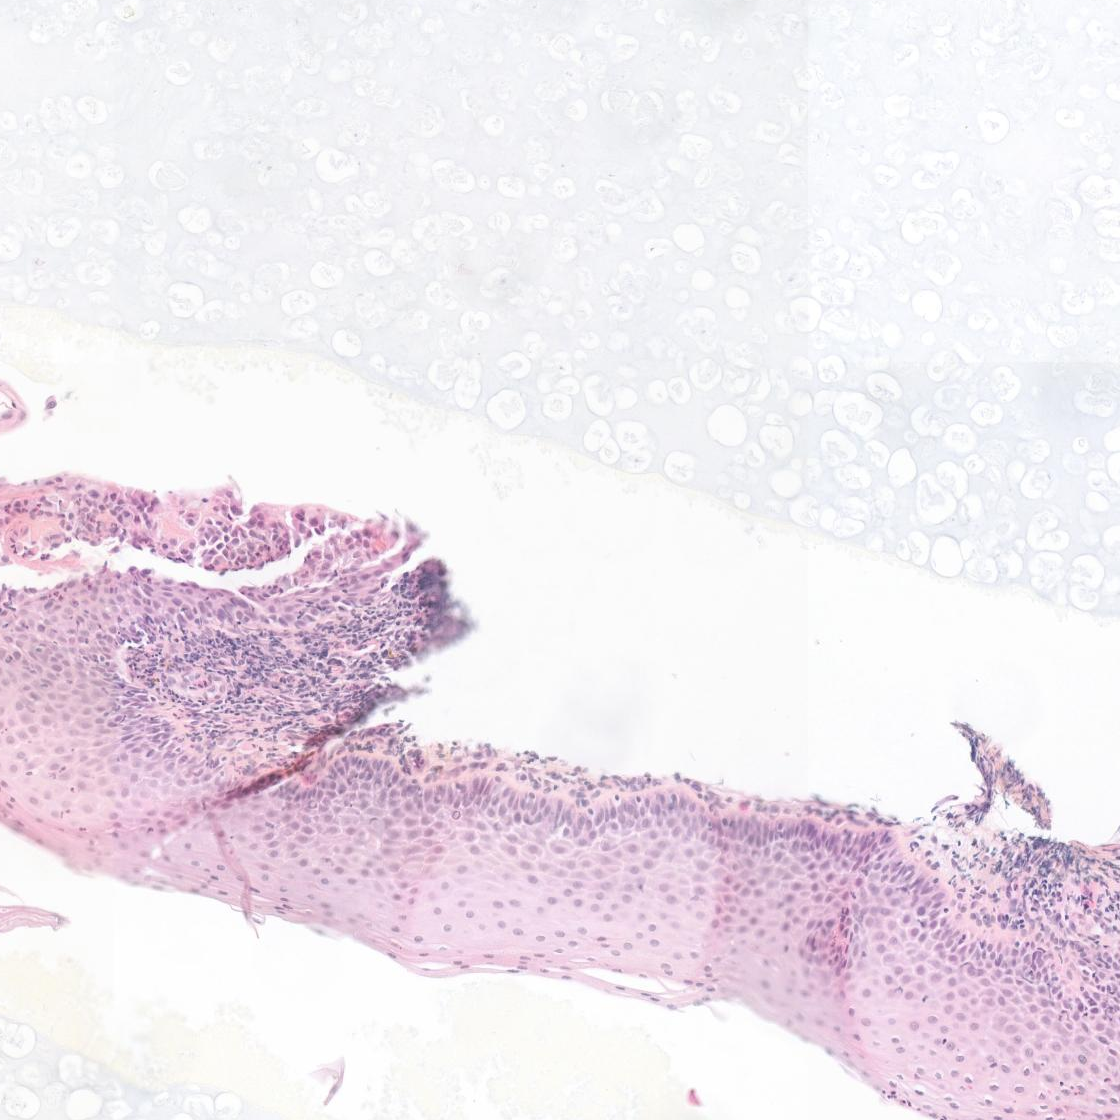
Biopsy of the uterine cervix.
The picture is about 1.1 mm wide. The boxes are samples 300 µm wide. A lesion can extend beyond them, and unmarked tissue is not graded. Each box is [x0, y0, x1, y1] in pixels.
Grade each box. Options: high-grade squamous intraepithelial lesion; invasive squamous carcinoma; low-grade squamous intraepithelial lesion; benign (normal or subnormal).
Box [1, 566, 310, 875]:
Benign (normal or subnormal).
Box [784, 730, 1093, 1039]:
Benign (normal or subnormal).
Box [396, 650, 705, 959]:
Benign (normal or subnormal).